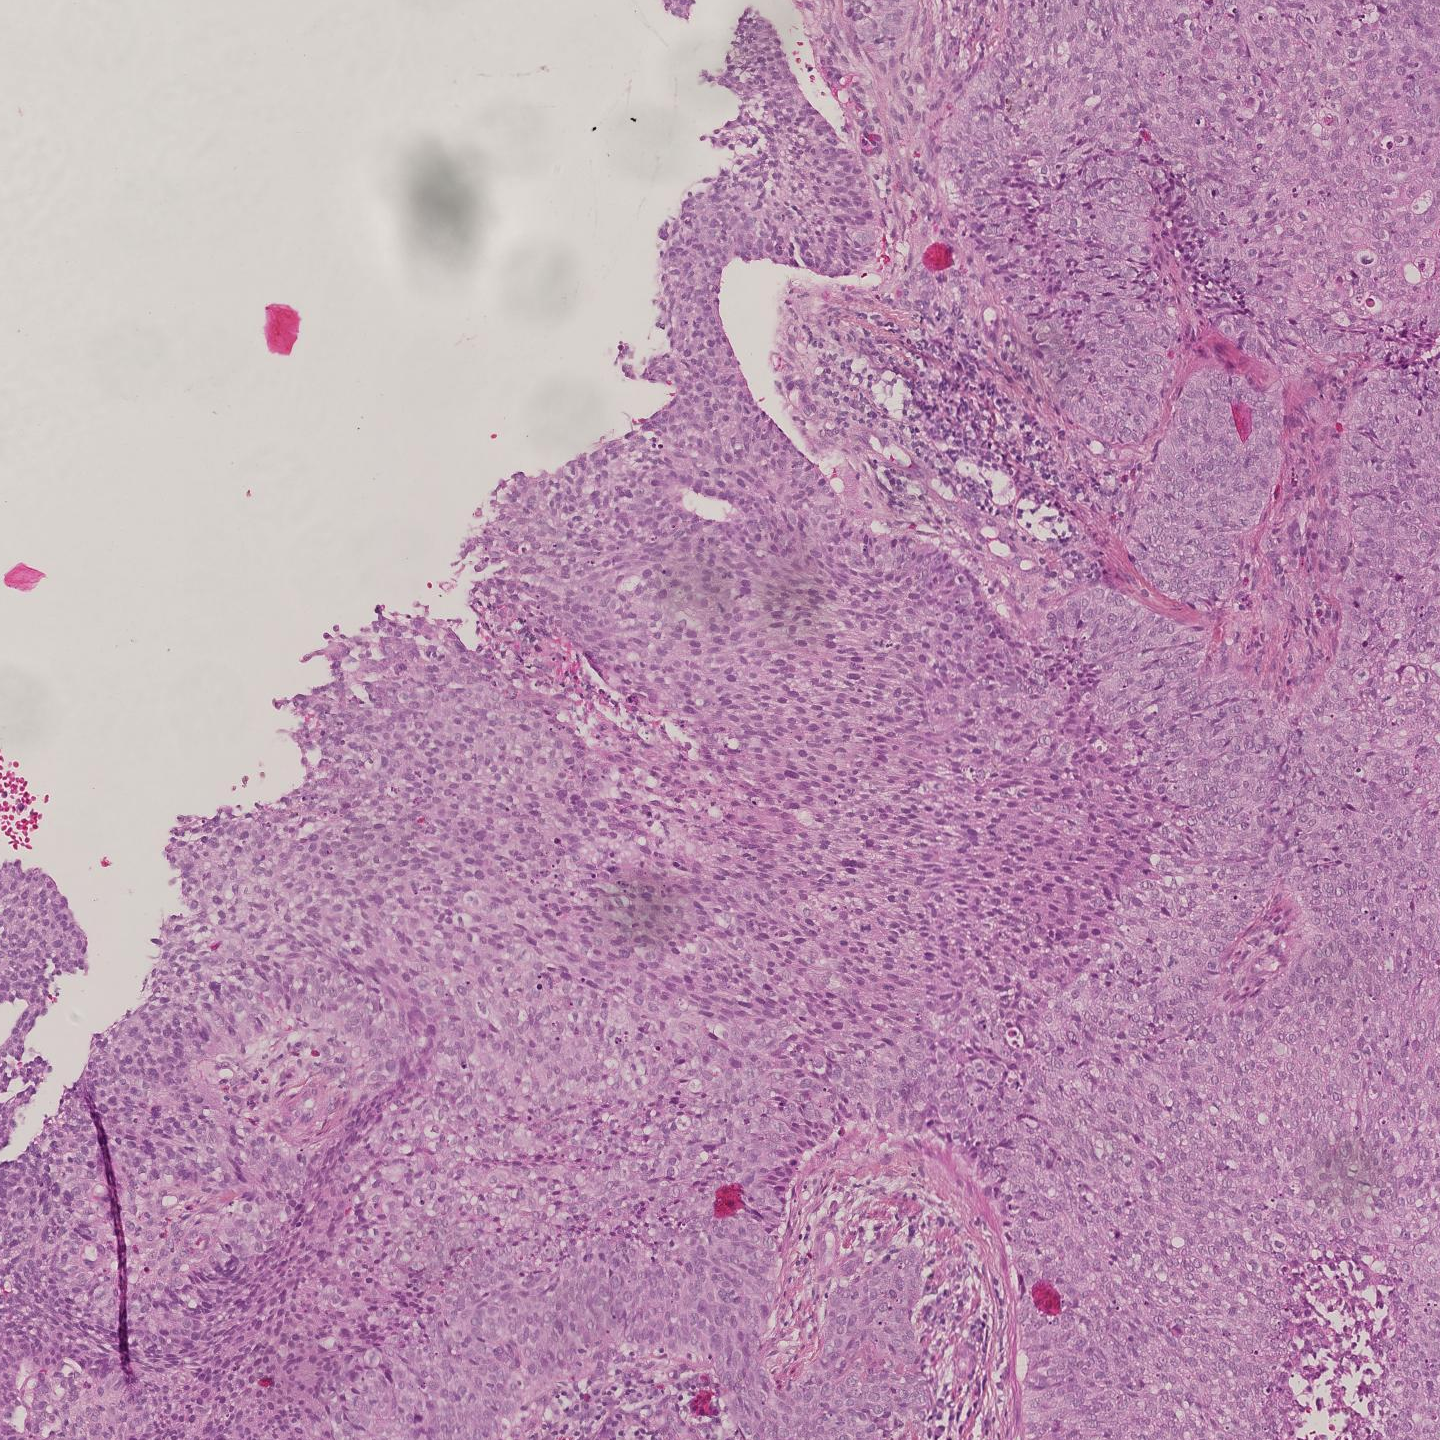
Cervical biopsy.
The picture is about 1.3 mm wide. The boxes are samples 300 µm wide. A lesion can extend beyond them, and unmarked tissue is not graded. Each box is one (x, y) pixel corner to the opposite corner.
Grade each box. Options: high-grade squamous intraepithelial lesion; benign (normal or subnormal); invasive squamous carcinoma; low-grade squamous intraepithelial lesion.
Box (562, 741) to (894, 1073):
Invasive squamous carcinoma.